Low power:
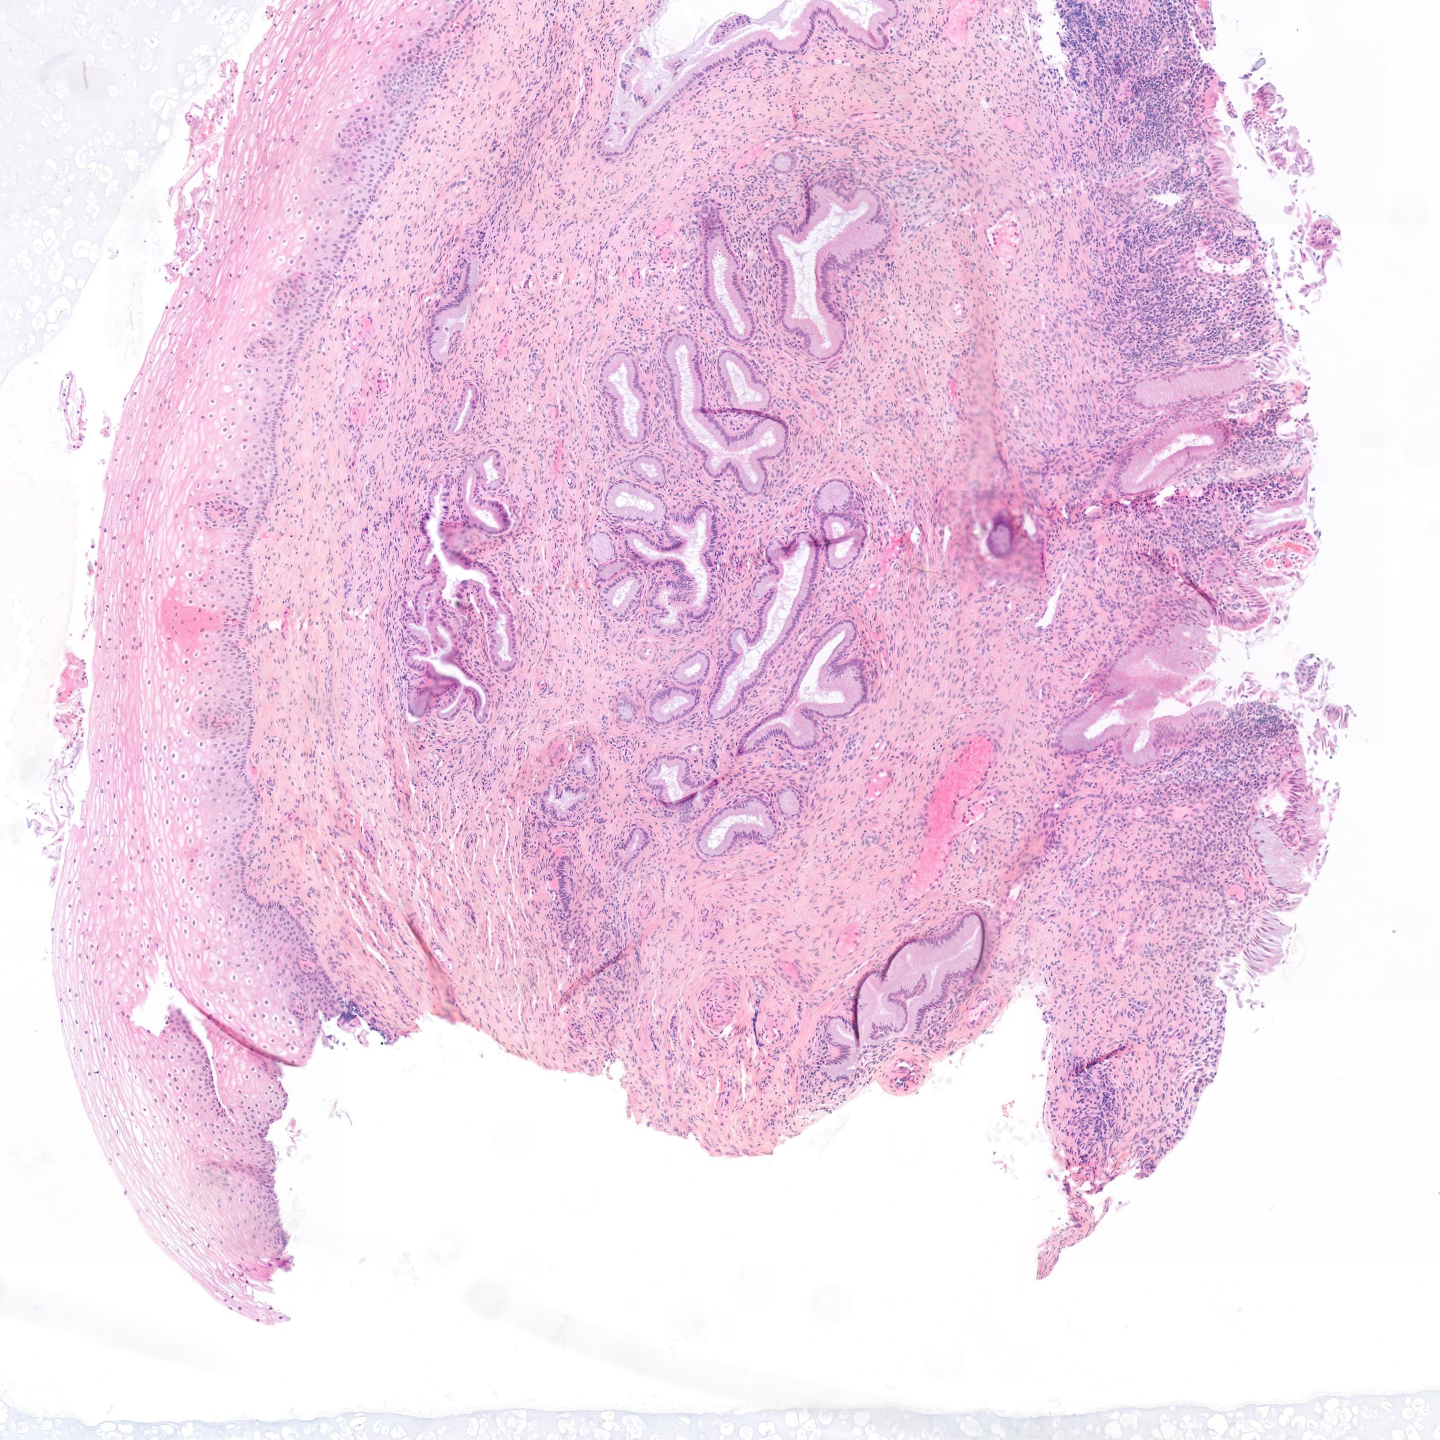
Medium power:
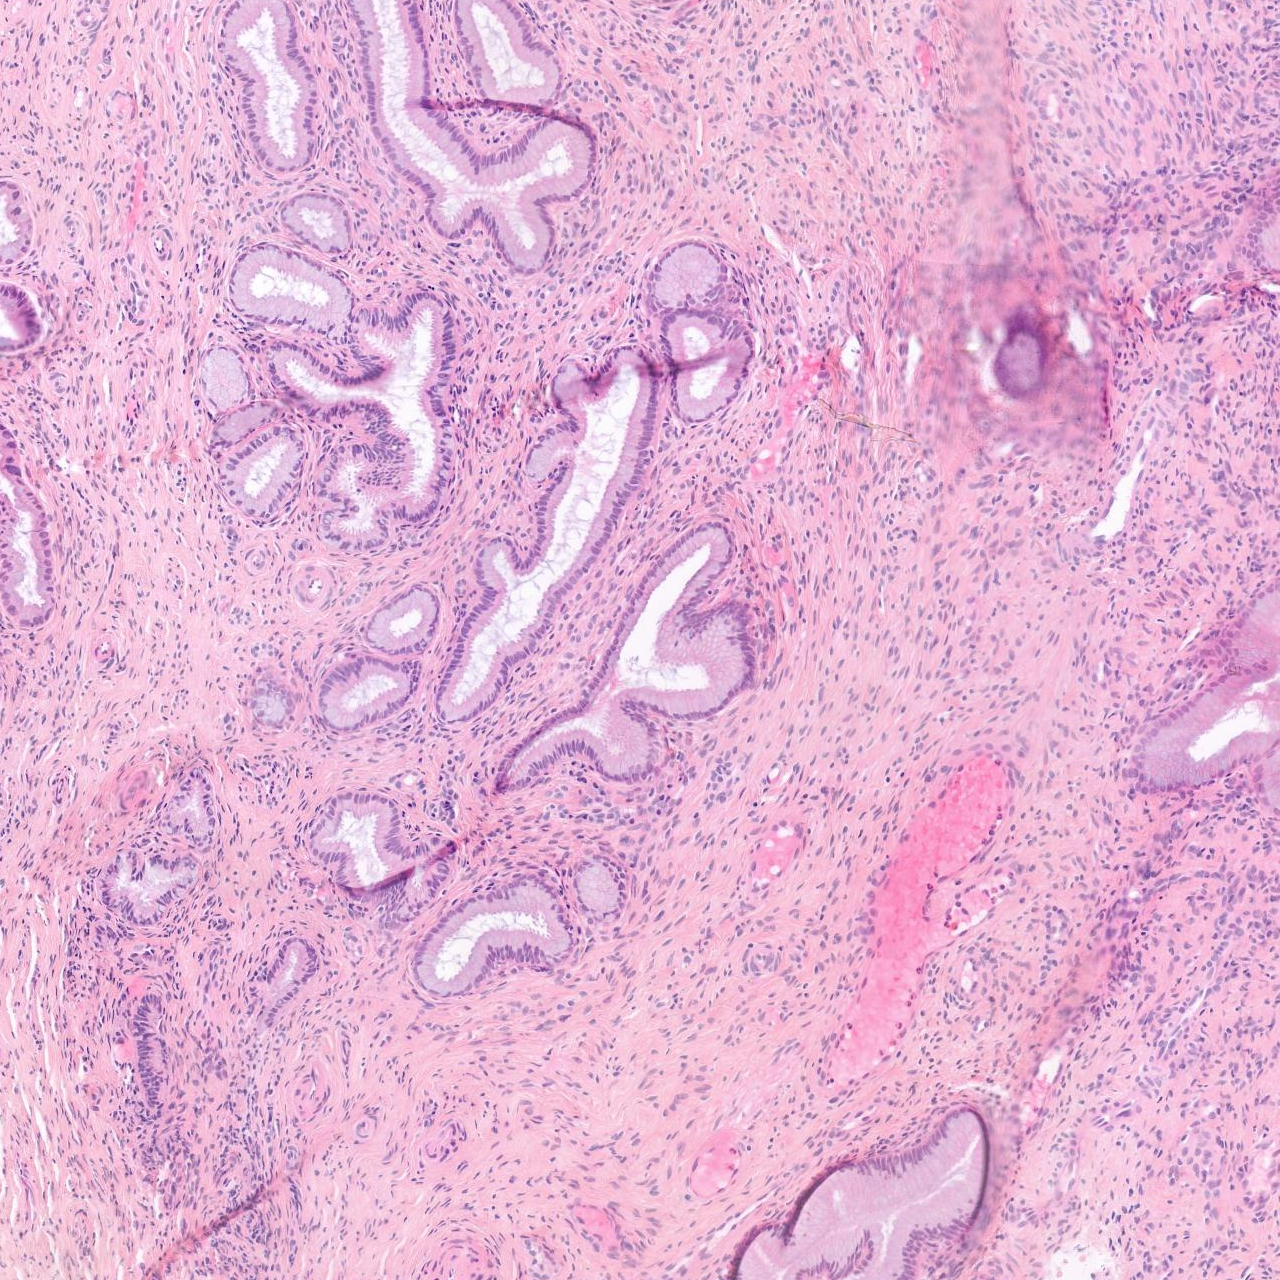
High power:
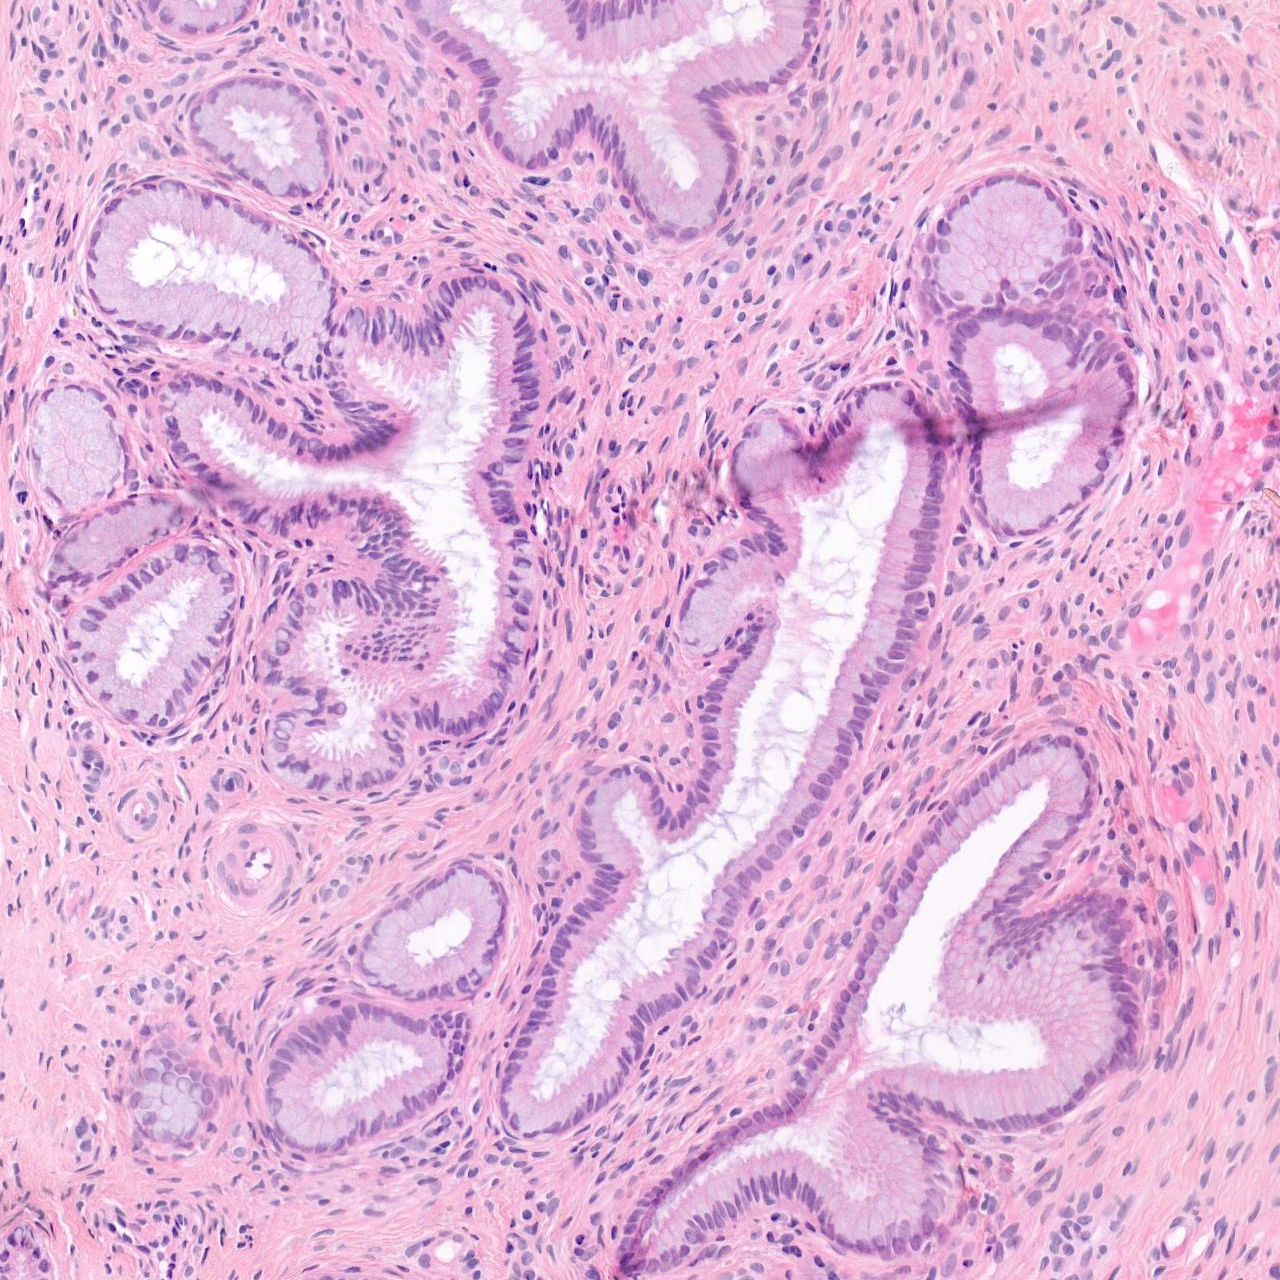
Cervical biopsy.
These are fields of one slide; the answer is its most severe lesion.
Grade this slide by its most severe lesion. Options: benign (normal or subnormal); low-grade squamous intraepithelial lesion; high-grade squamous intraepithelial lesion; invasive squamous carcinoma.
Benign (normal or subnormal).